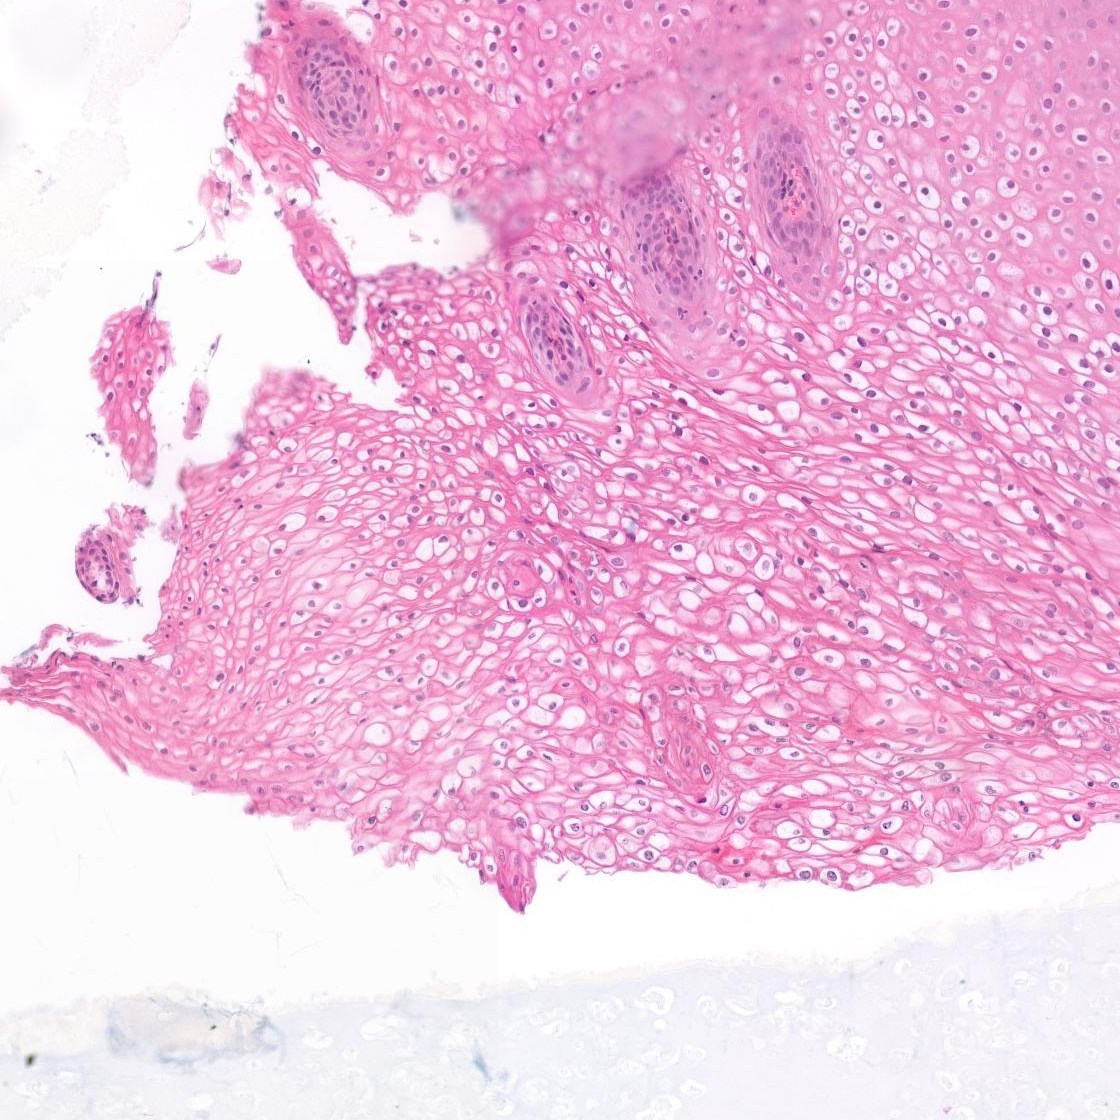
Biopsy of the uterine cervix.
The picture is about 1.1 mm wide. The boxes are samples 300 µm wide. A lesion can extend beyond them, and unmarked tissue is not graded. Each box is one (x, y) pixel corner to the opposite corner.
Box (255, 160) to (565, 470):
LSIL (low-grade squamous intraepithelial lesion).
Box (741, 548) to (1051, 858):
LSIL (low-grade squamous intraepithelial lesion).